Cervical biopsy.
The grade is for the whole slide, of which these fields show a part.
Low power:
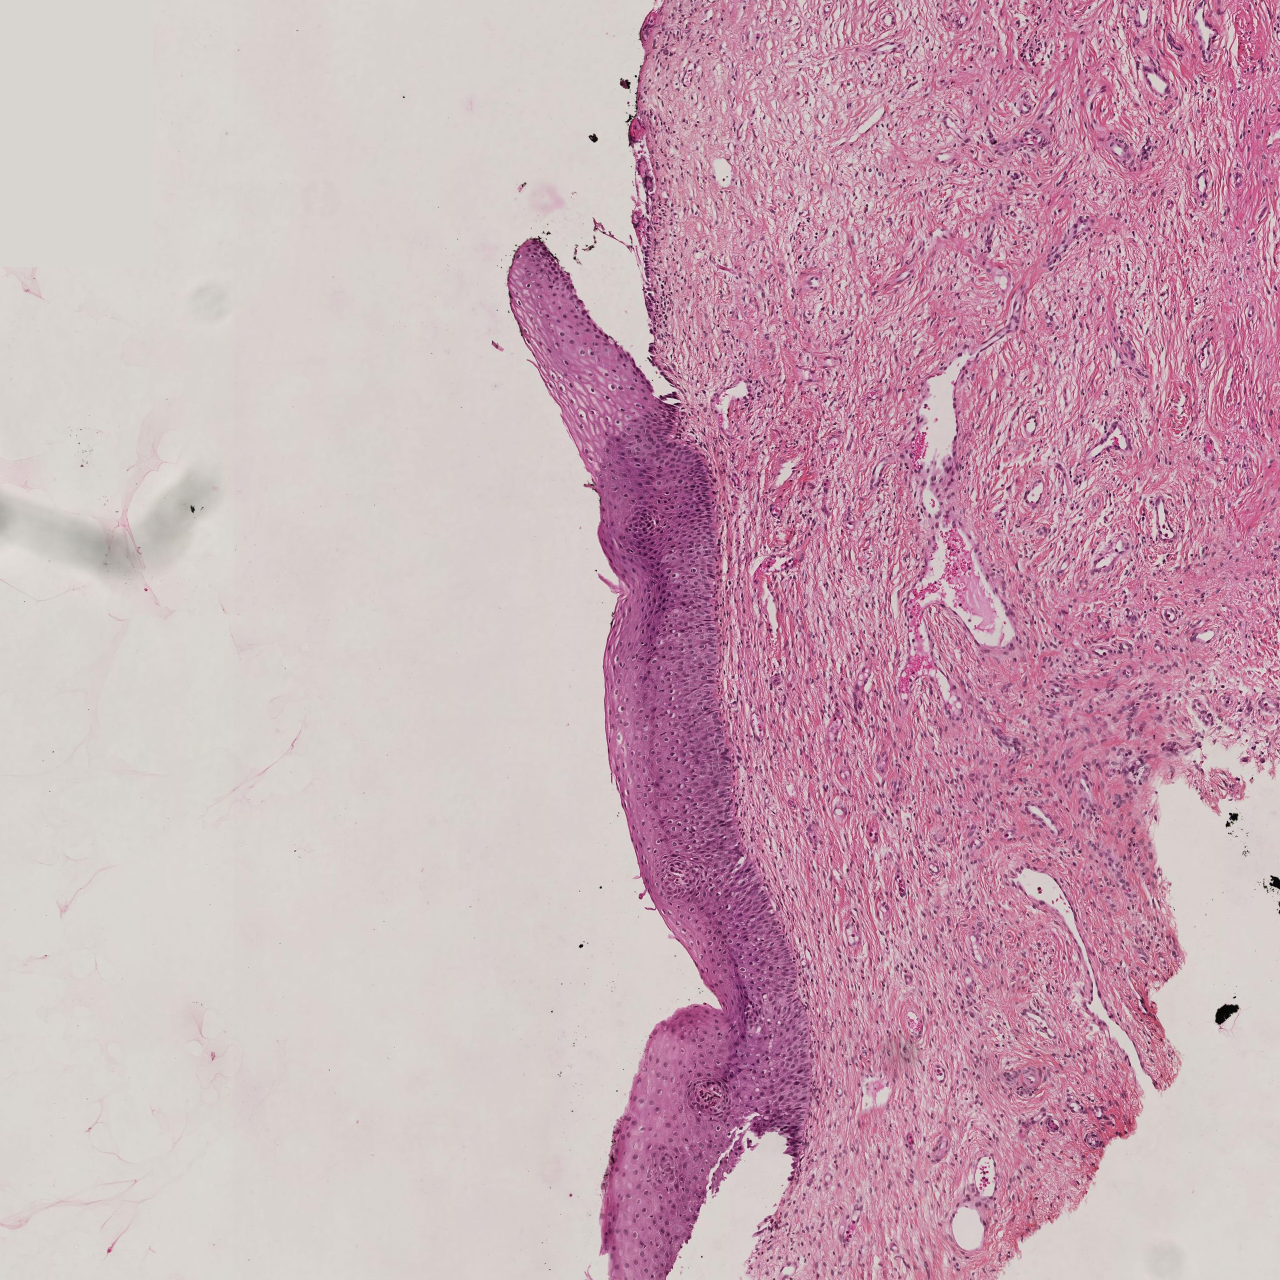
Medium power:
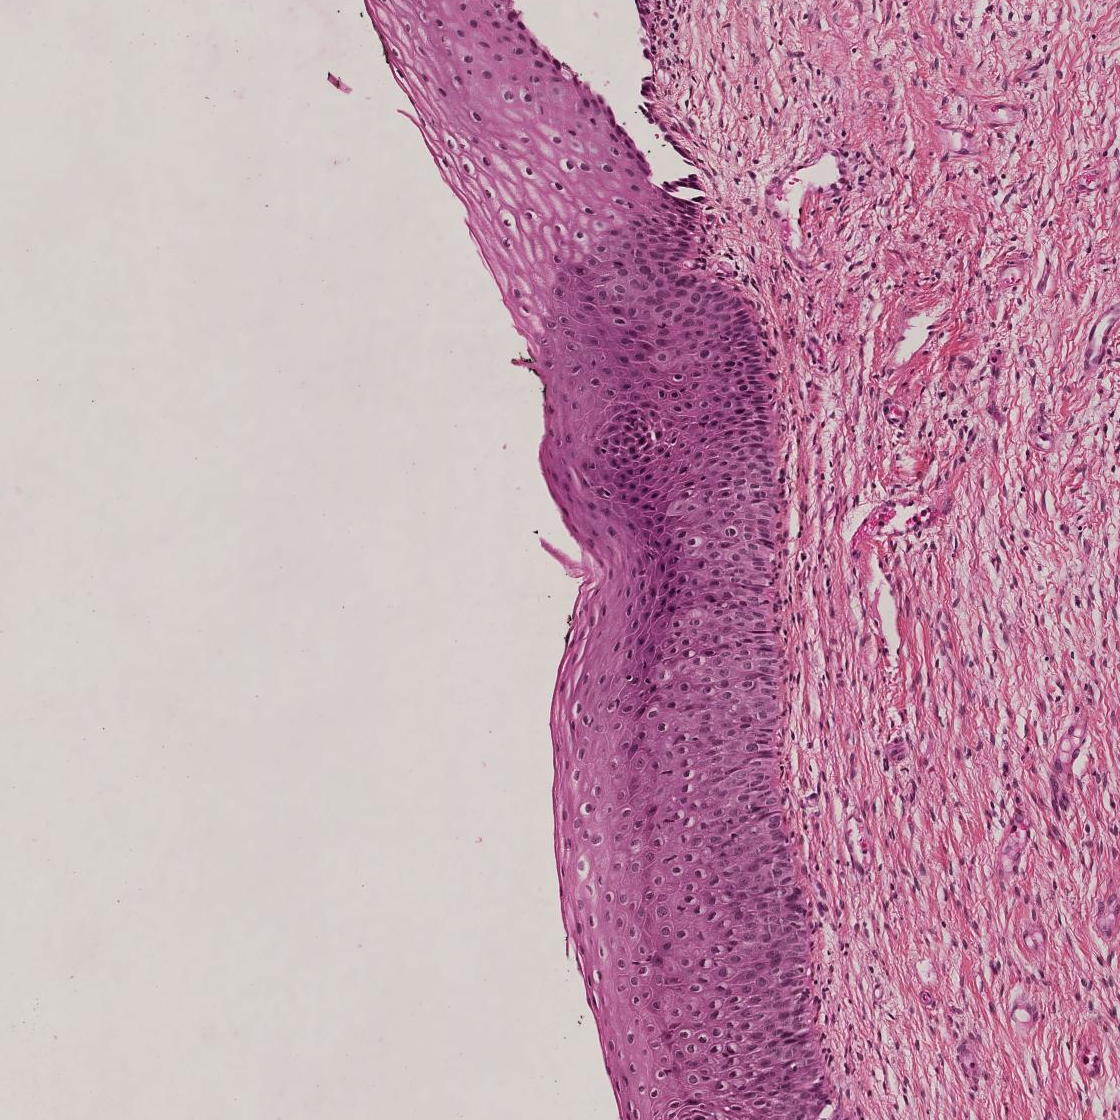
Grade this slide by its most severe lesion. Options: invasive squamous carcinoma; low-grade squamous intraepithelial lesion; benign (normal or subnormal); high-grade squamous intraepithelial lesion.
Benign (normal or subnormal).